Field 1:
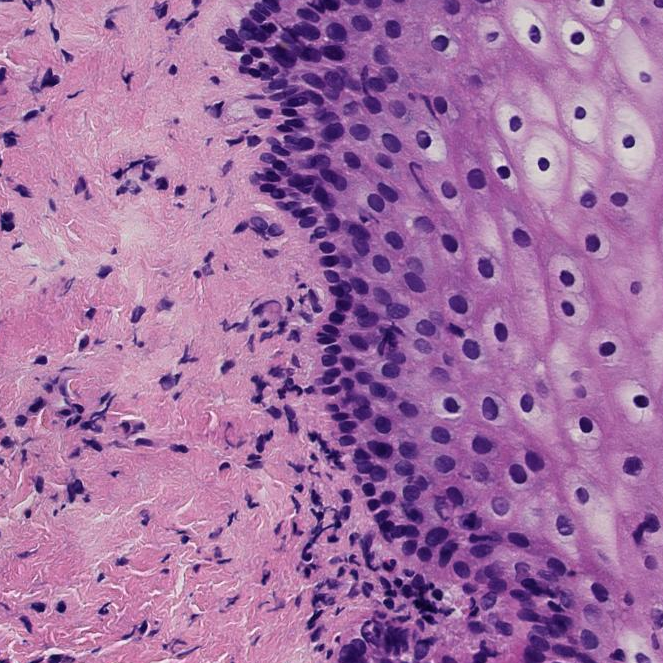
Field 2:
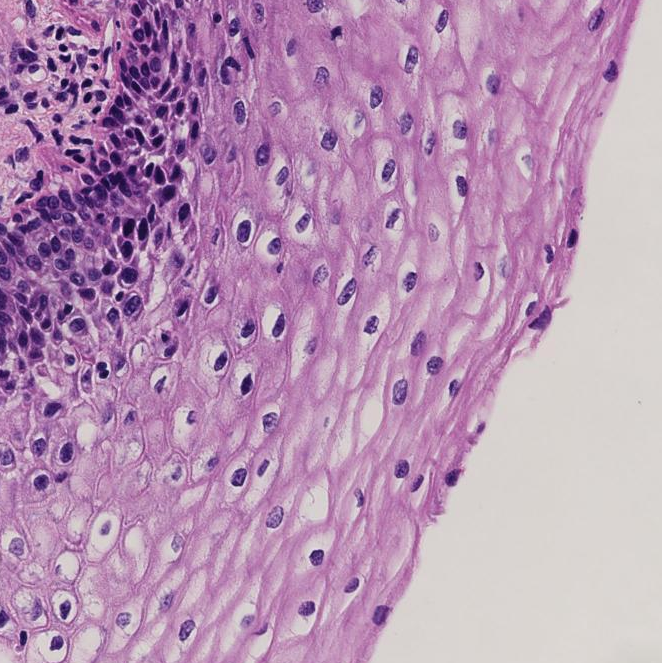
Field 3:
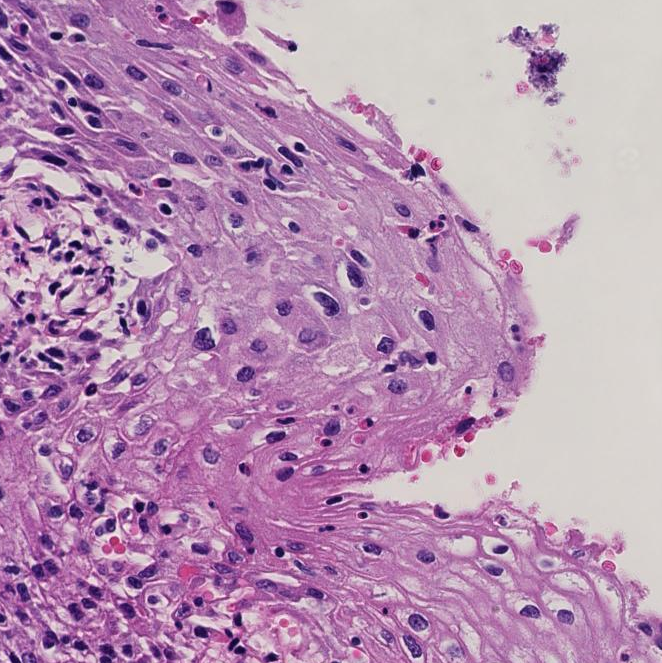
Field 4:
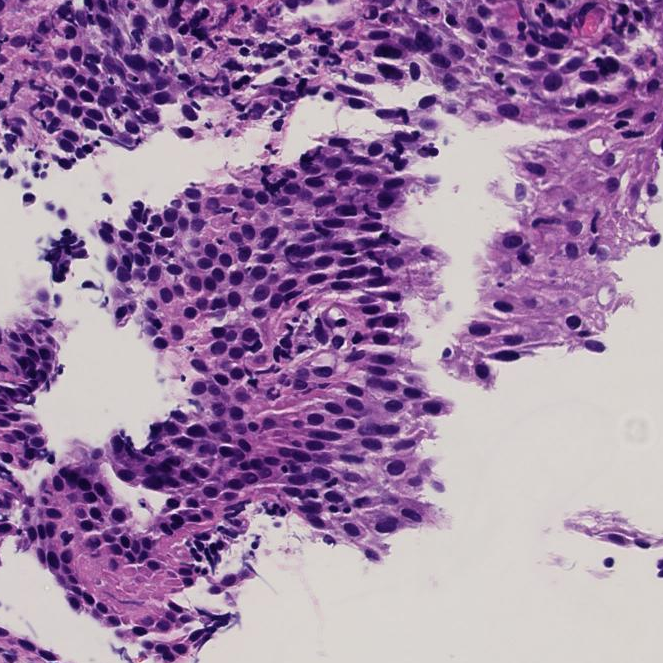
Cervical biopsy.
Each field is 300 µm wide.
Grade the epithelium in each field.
Field 1: benign.
Field 2: benign.
Field 3: low-grade squamous intraepithelial lesion.
Field 4: HSIL (high-grade squamous intraepithelial lesion).